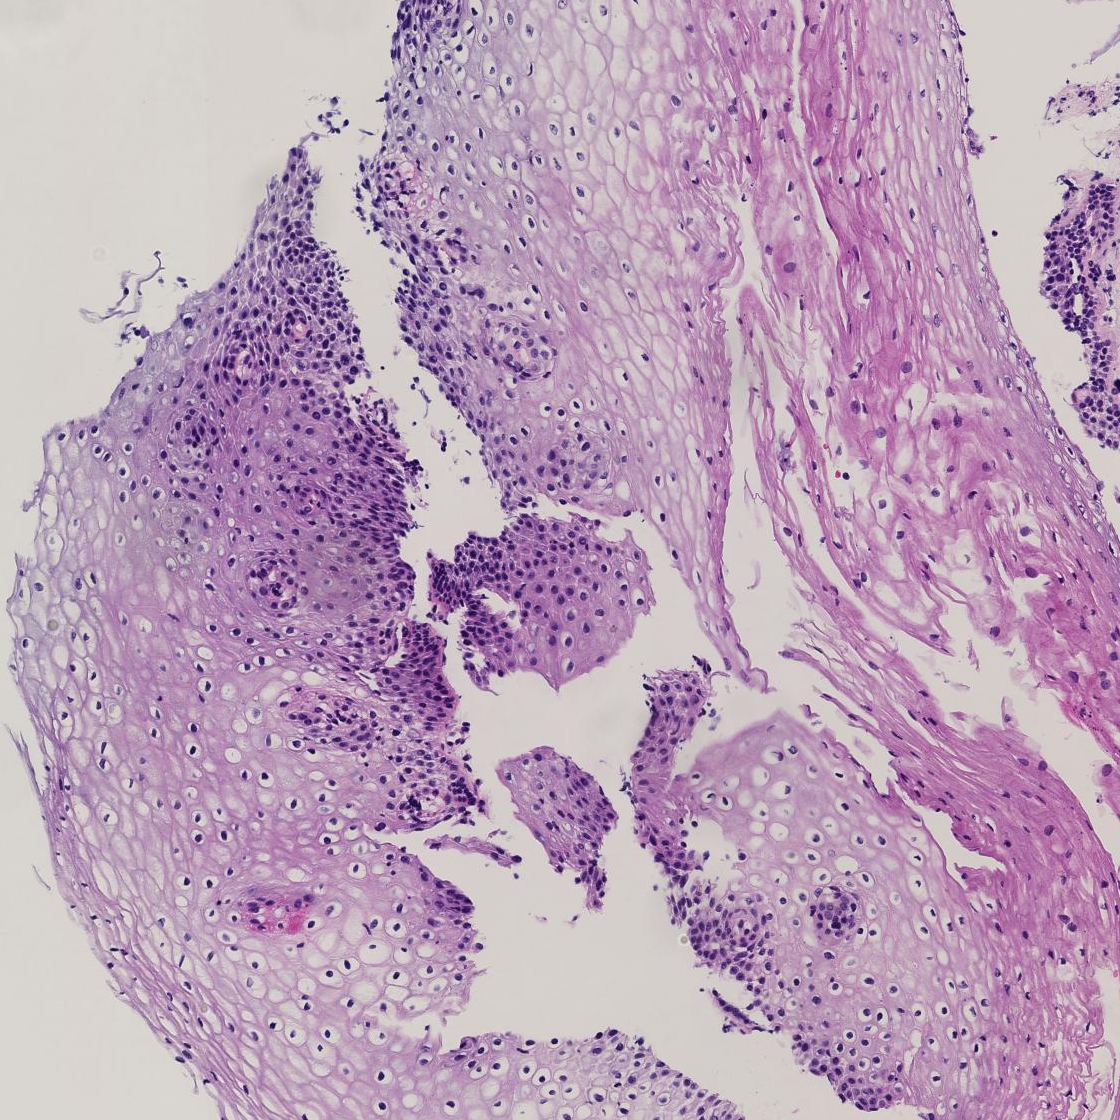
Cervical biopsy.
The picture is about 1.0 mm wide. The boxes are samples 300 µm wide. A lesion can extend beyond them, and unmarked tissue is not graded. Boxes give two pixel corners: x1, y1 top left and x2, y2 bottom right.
Benign (normal or subnormal): x1=99 y1=403 x2=430 y2=734; x1=301 y1=744 x2=632 y2=1075; x1=666 y1=742 x2=997 y2=1073